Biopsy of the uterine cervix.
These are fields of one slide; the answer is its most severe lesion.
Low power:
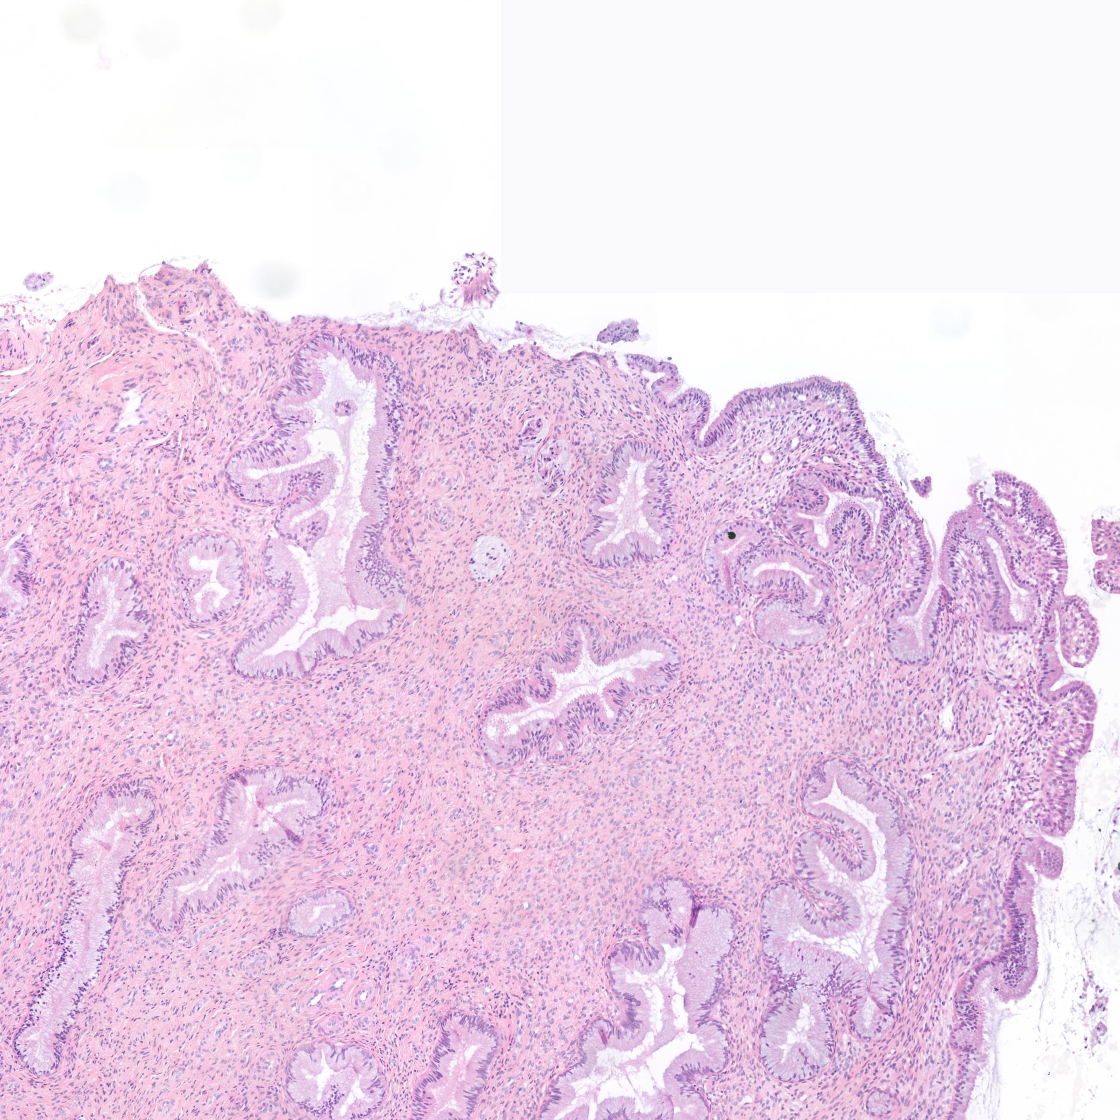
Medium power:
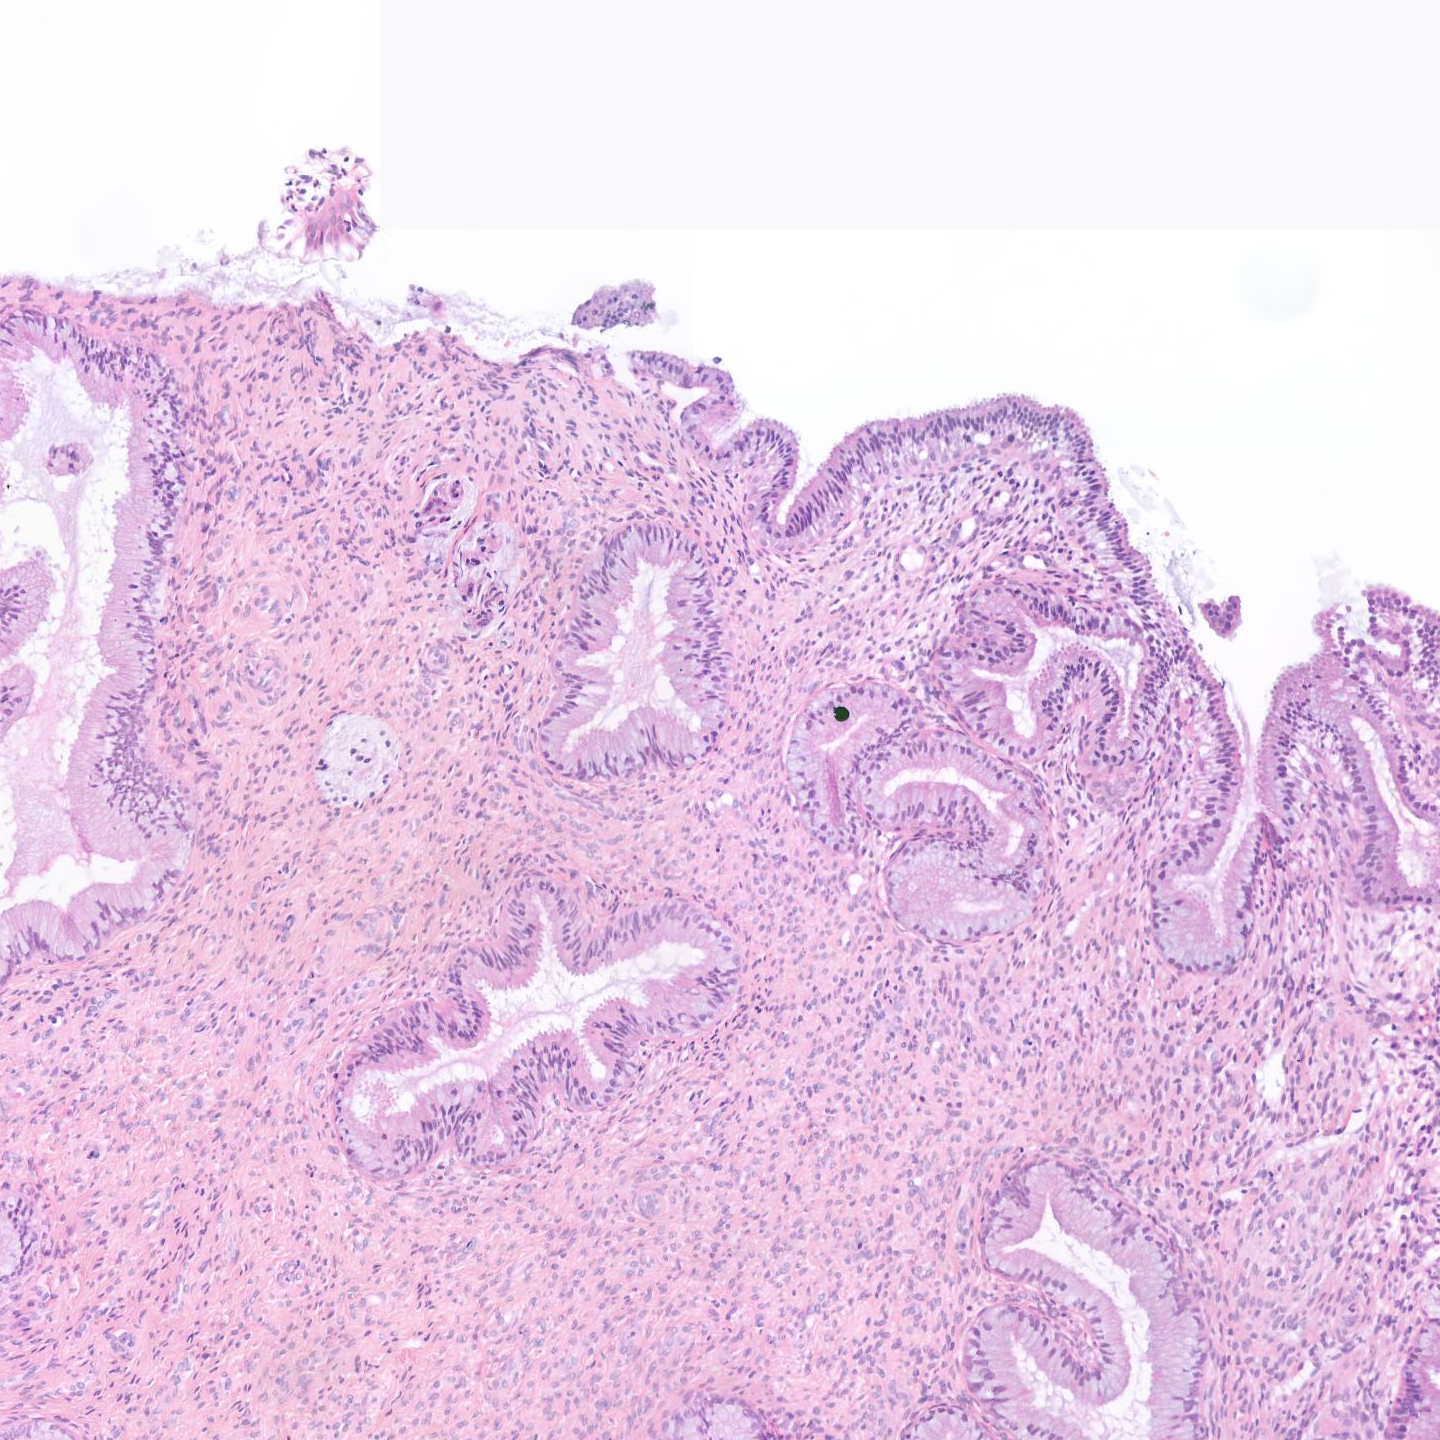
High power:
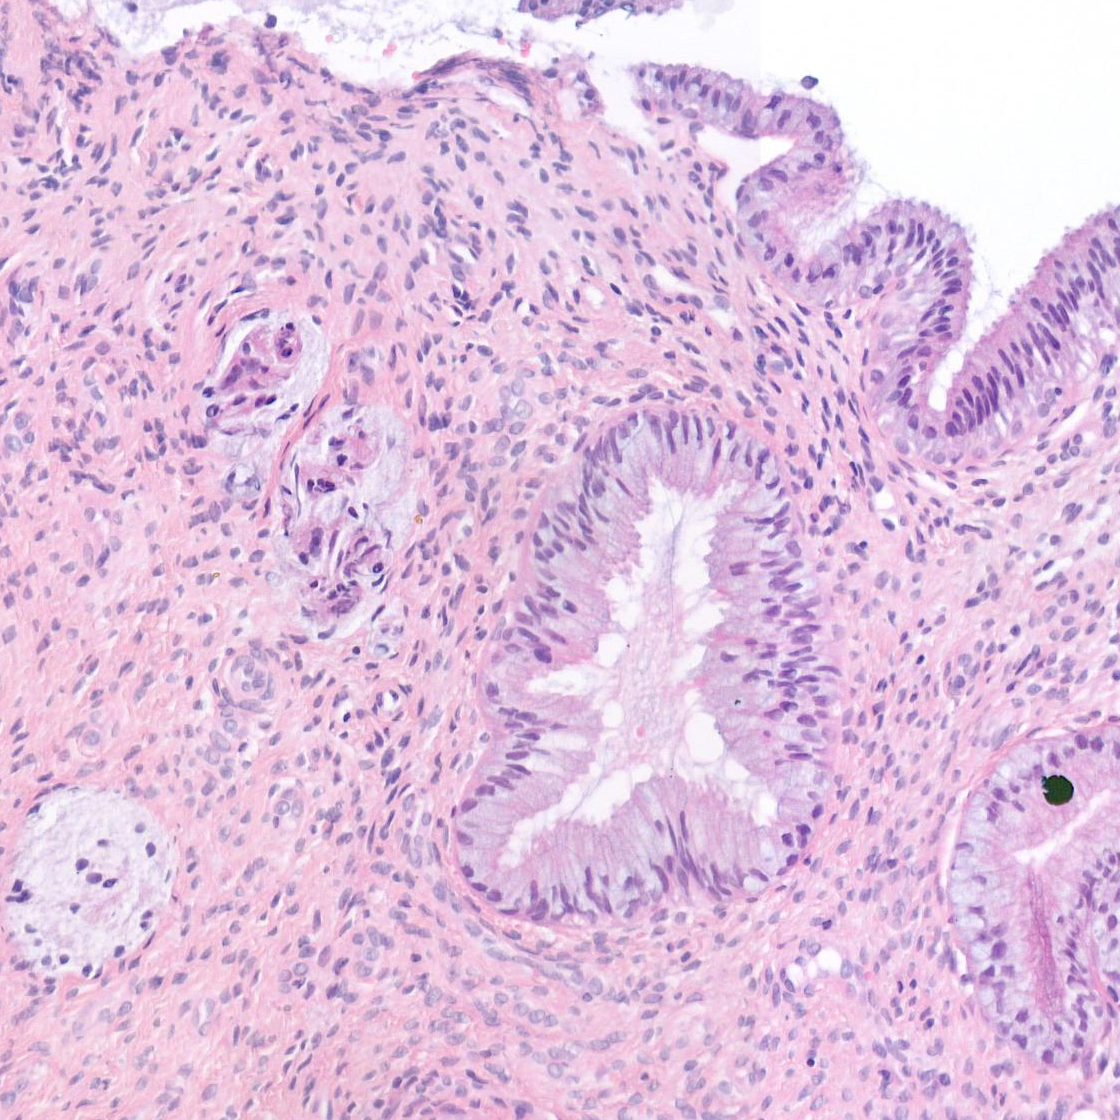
Benign.